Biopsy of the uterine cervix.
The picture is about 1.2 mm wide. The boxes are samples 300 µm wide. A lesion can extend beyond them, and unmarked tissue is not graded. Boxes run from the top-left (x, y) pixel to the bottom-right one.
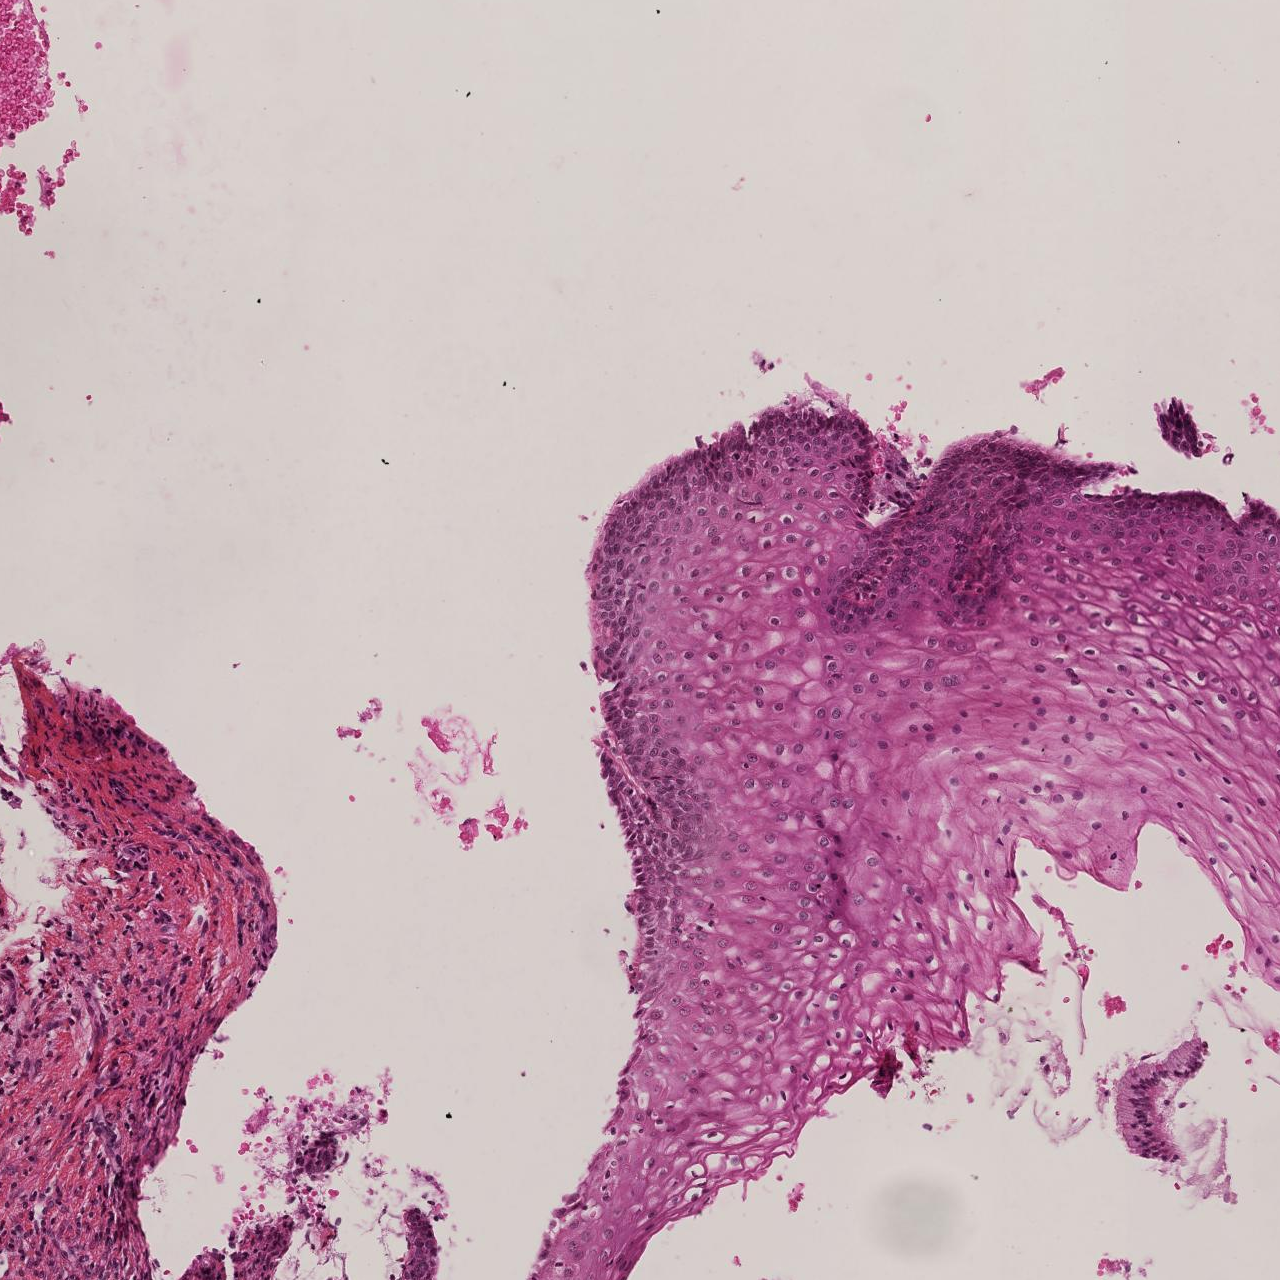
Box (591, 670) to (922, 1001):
Benign.